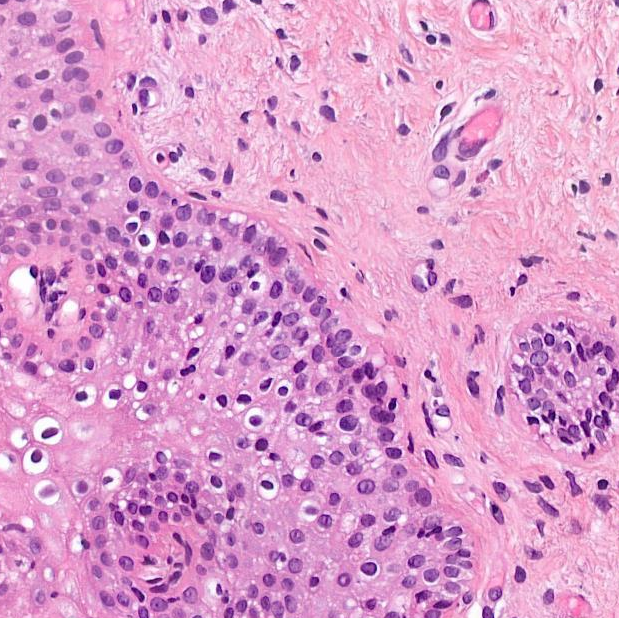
Biopsy of the uterine cervix.
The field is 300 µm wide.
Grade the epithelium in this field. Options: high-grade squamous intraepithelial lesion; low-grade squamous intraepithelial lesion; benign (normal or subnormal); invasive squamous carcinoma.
Benign (normal or subnormal).